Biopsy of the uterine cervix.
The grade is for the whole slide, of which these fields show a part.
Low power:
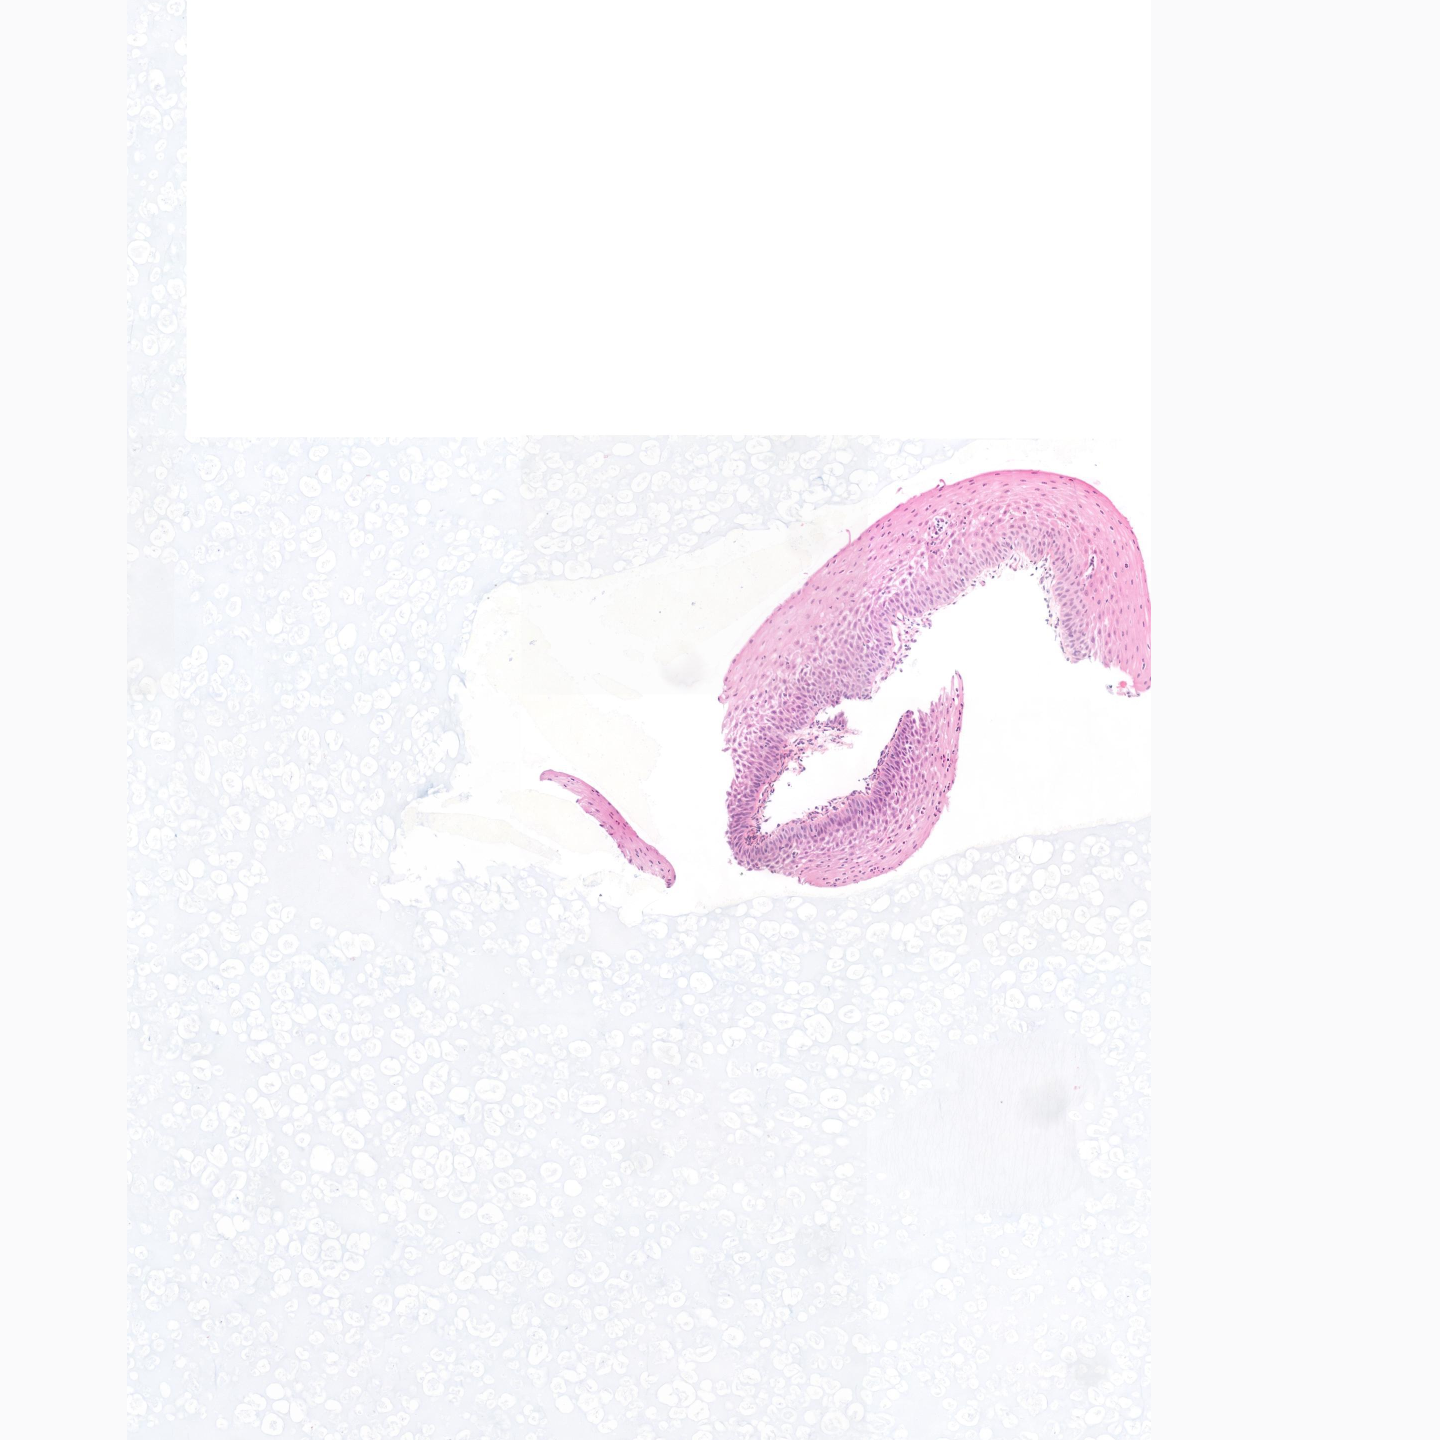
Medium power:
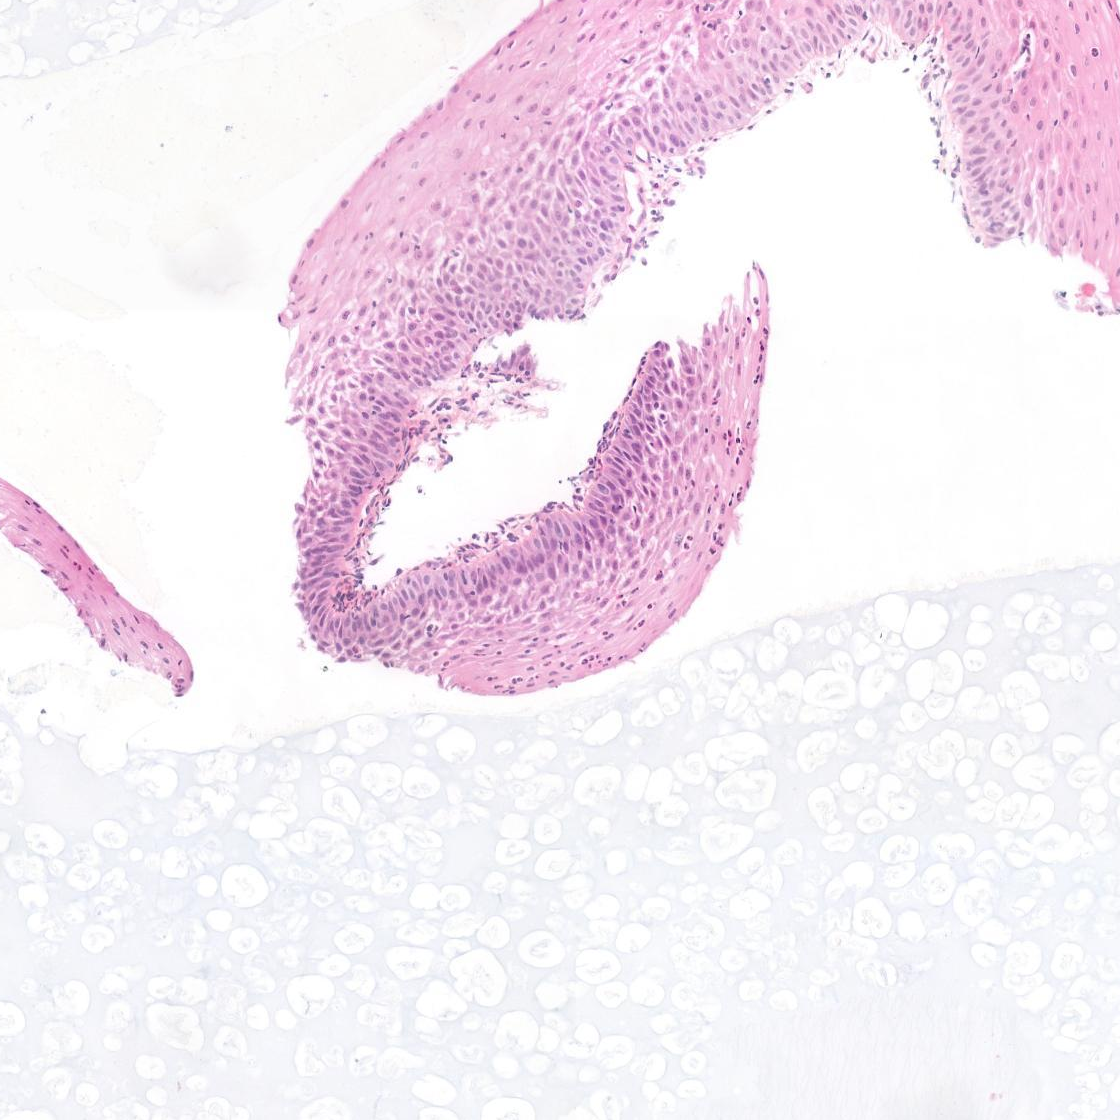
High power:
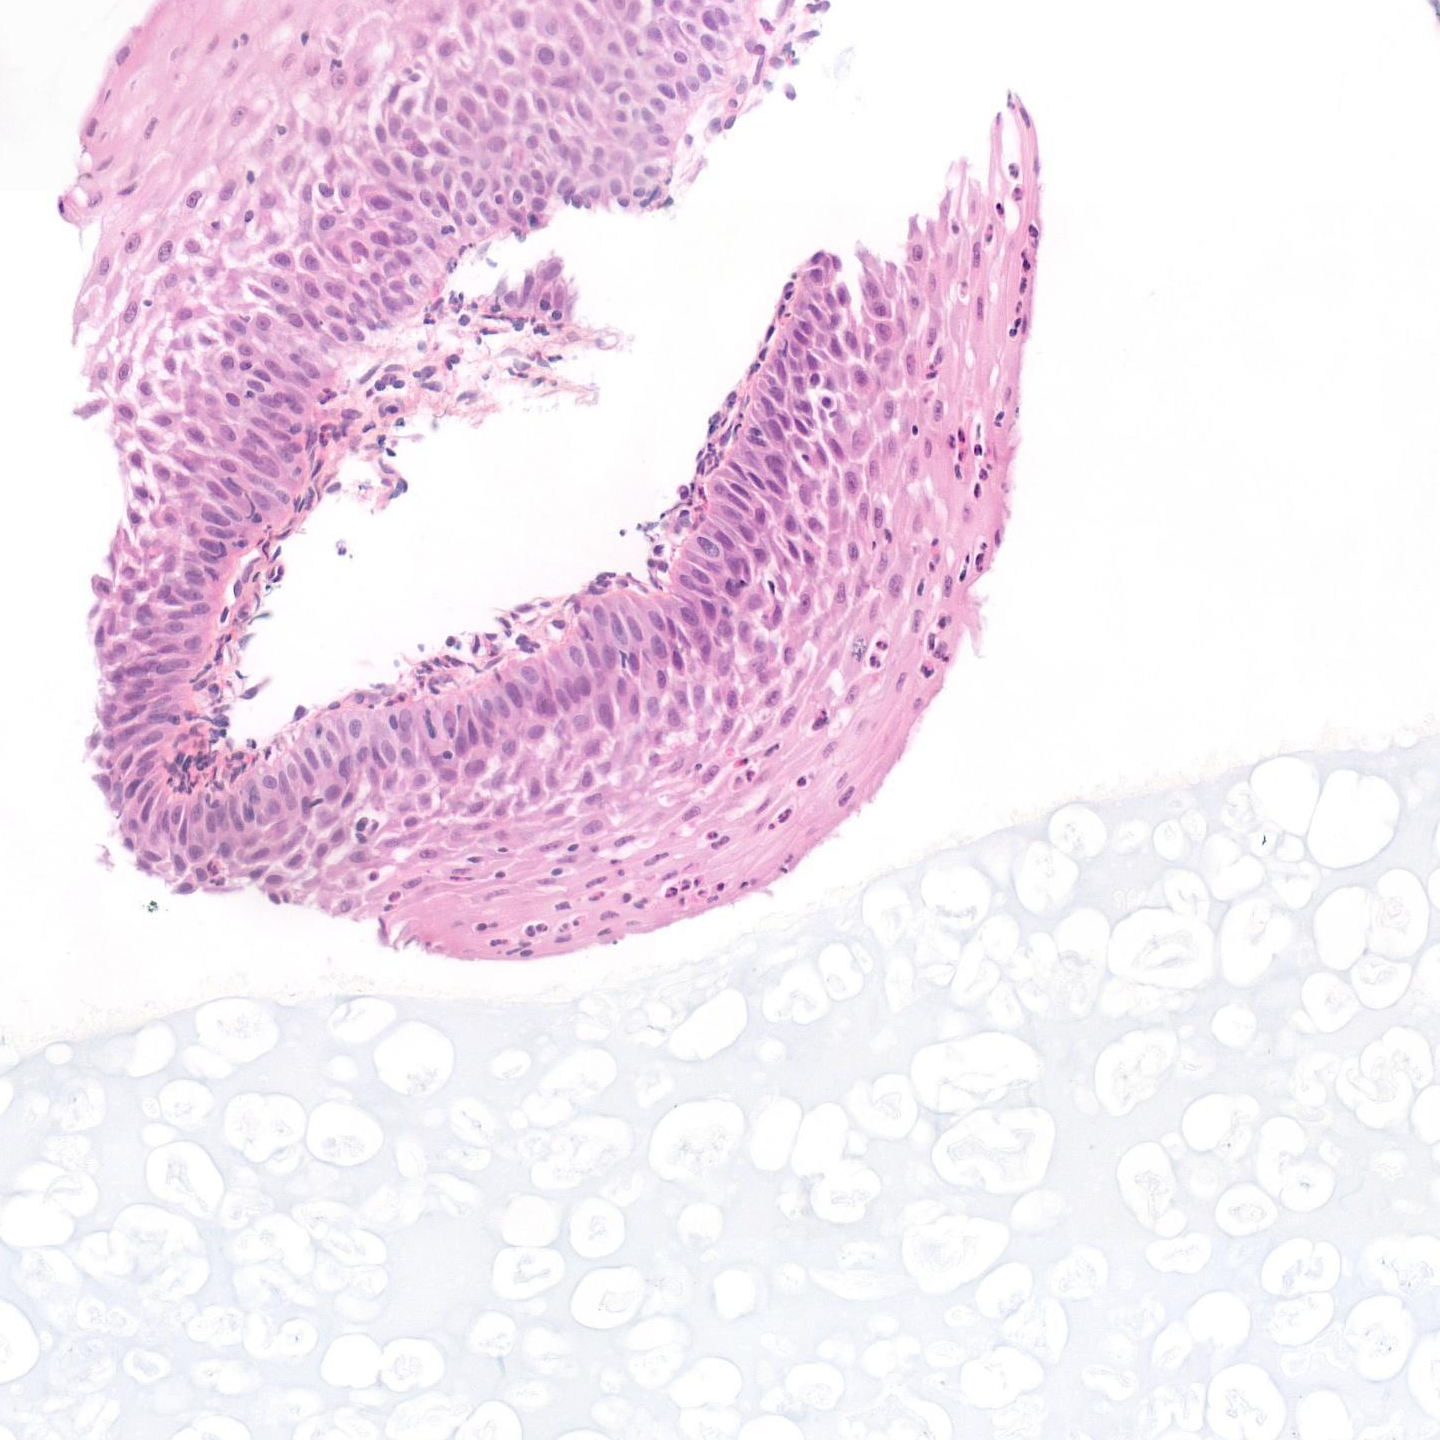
Benign (normal or subnormal).